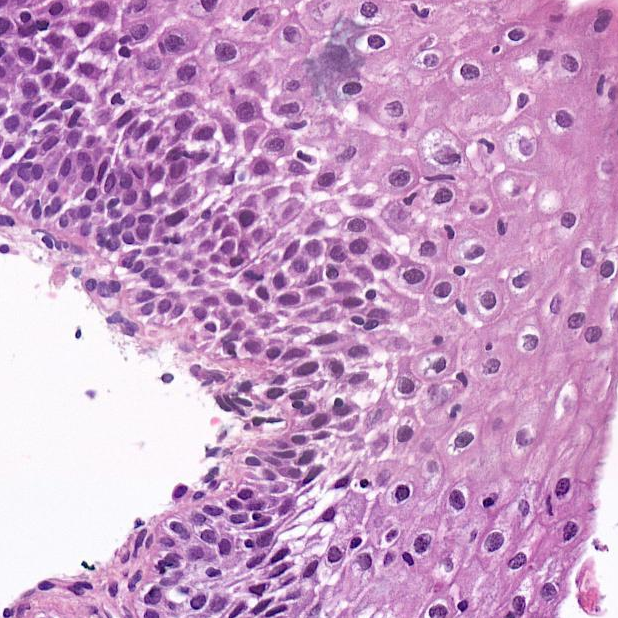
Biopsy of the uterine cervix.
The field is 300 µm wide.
Benign (normal or subnormal).